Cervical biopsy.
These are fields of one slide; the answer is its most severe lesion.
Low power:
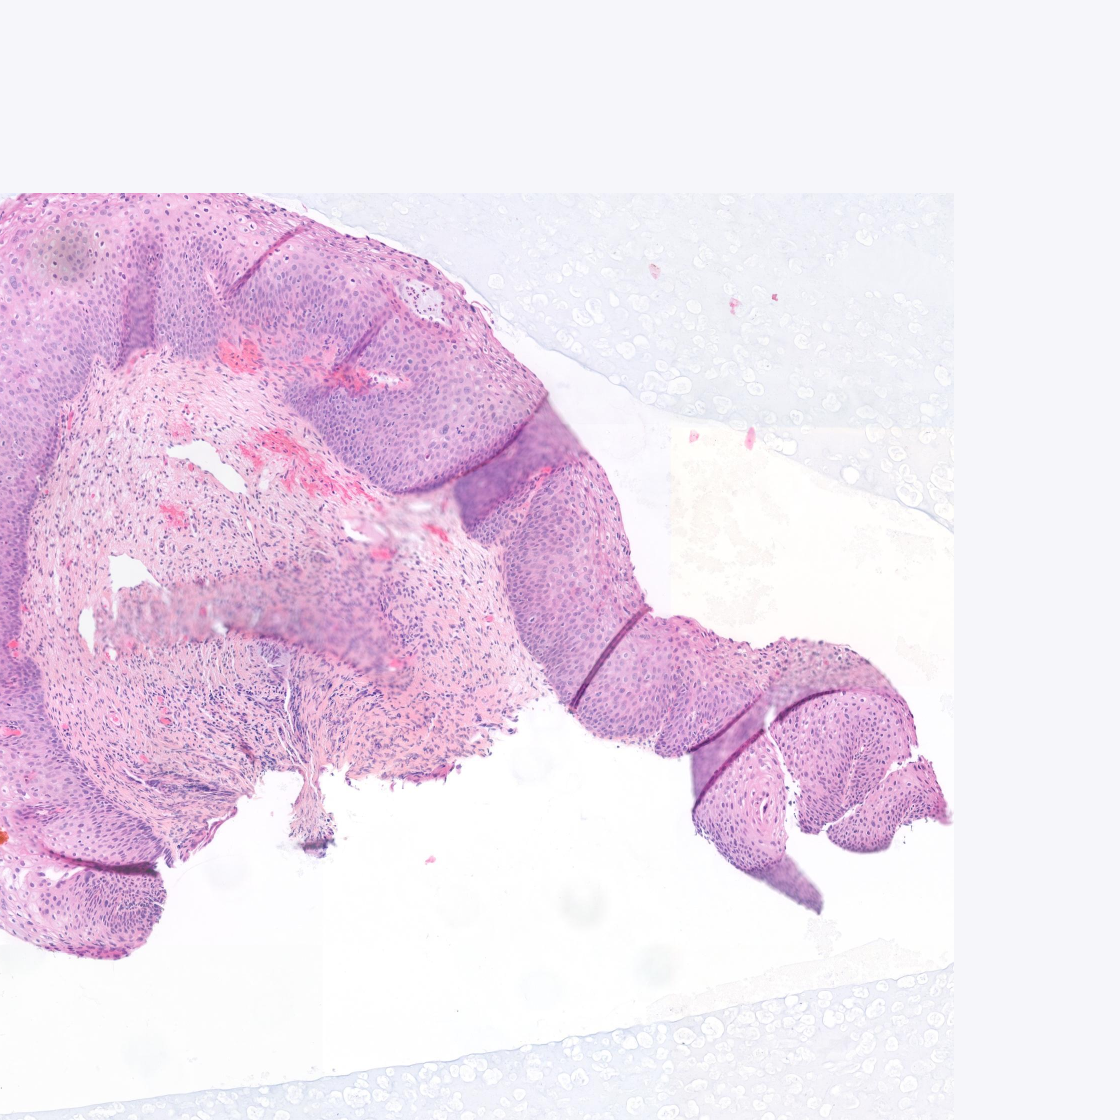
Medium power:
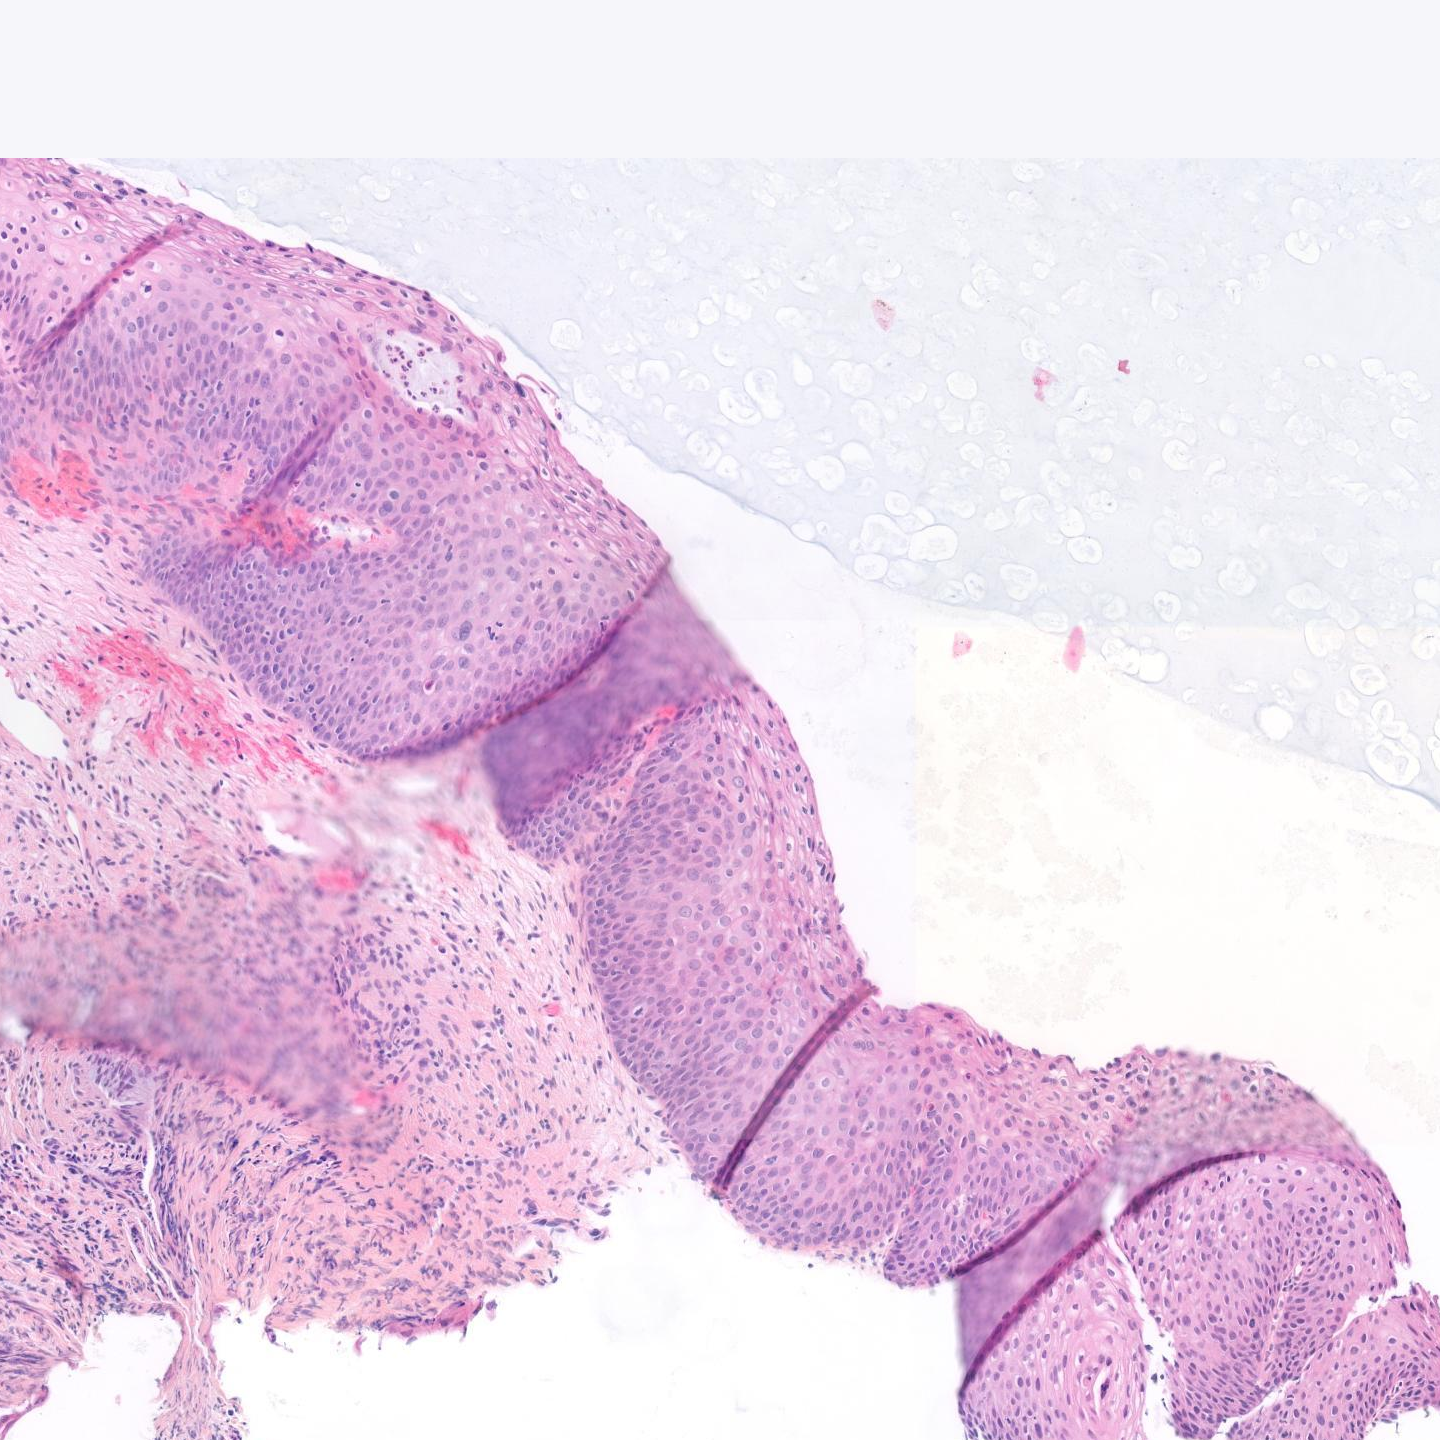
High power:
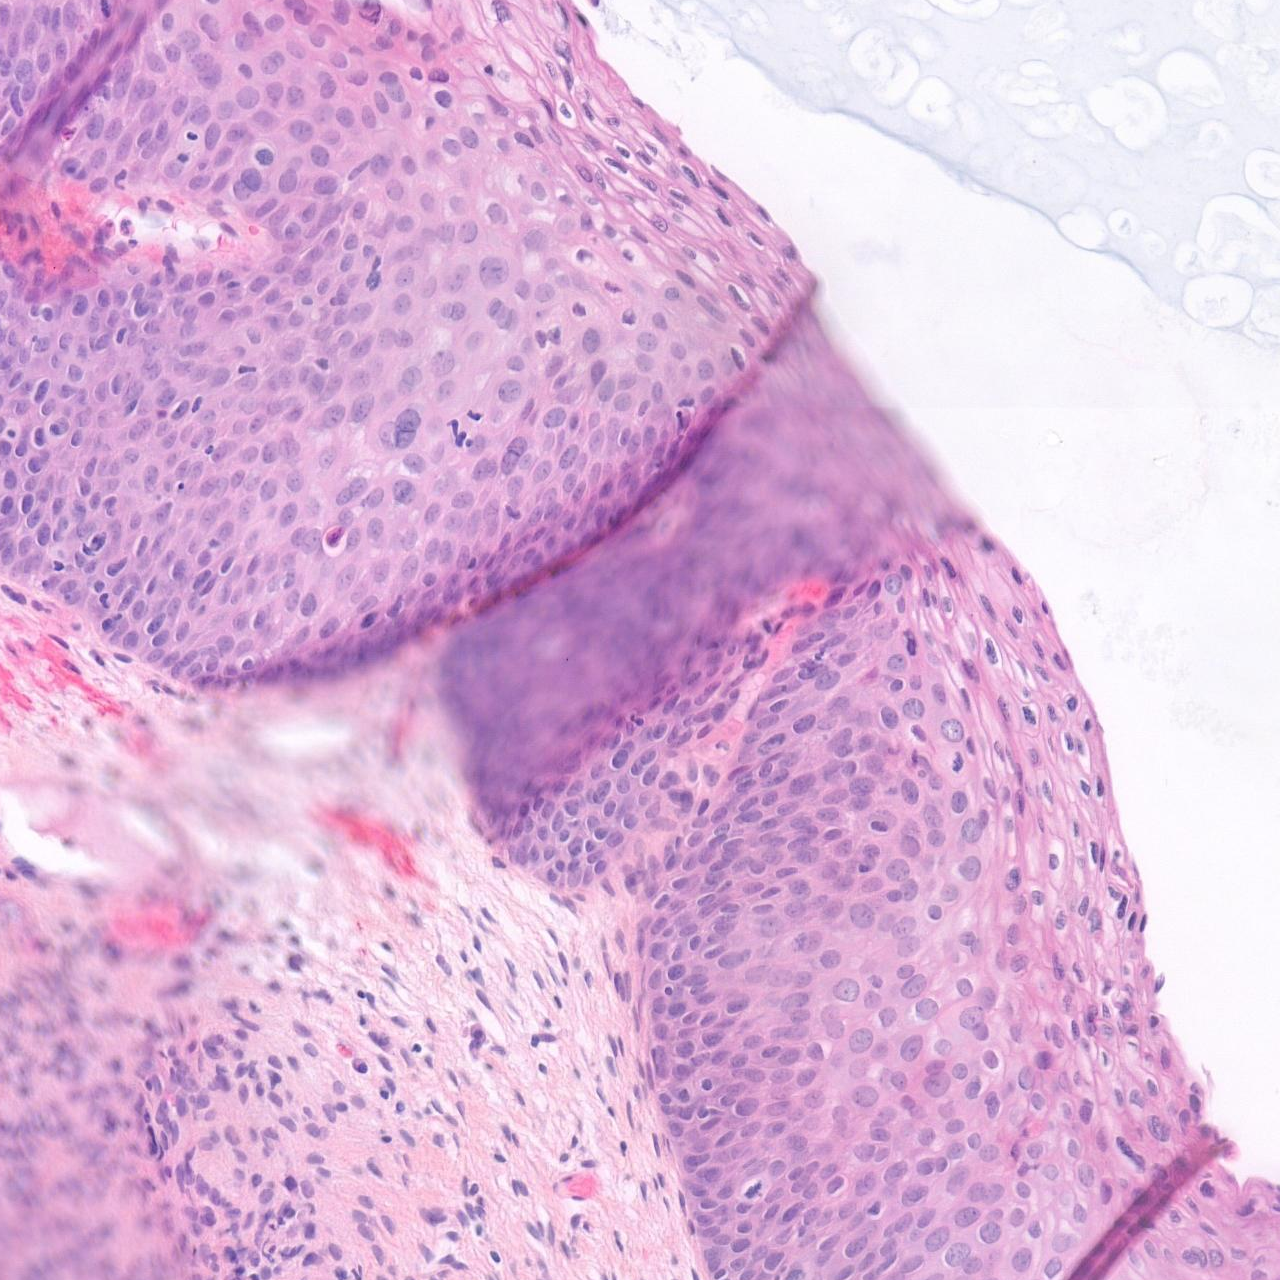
Most severe finding on the slide: HSIL (high-grade squamous intraepithelial lesion).